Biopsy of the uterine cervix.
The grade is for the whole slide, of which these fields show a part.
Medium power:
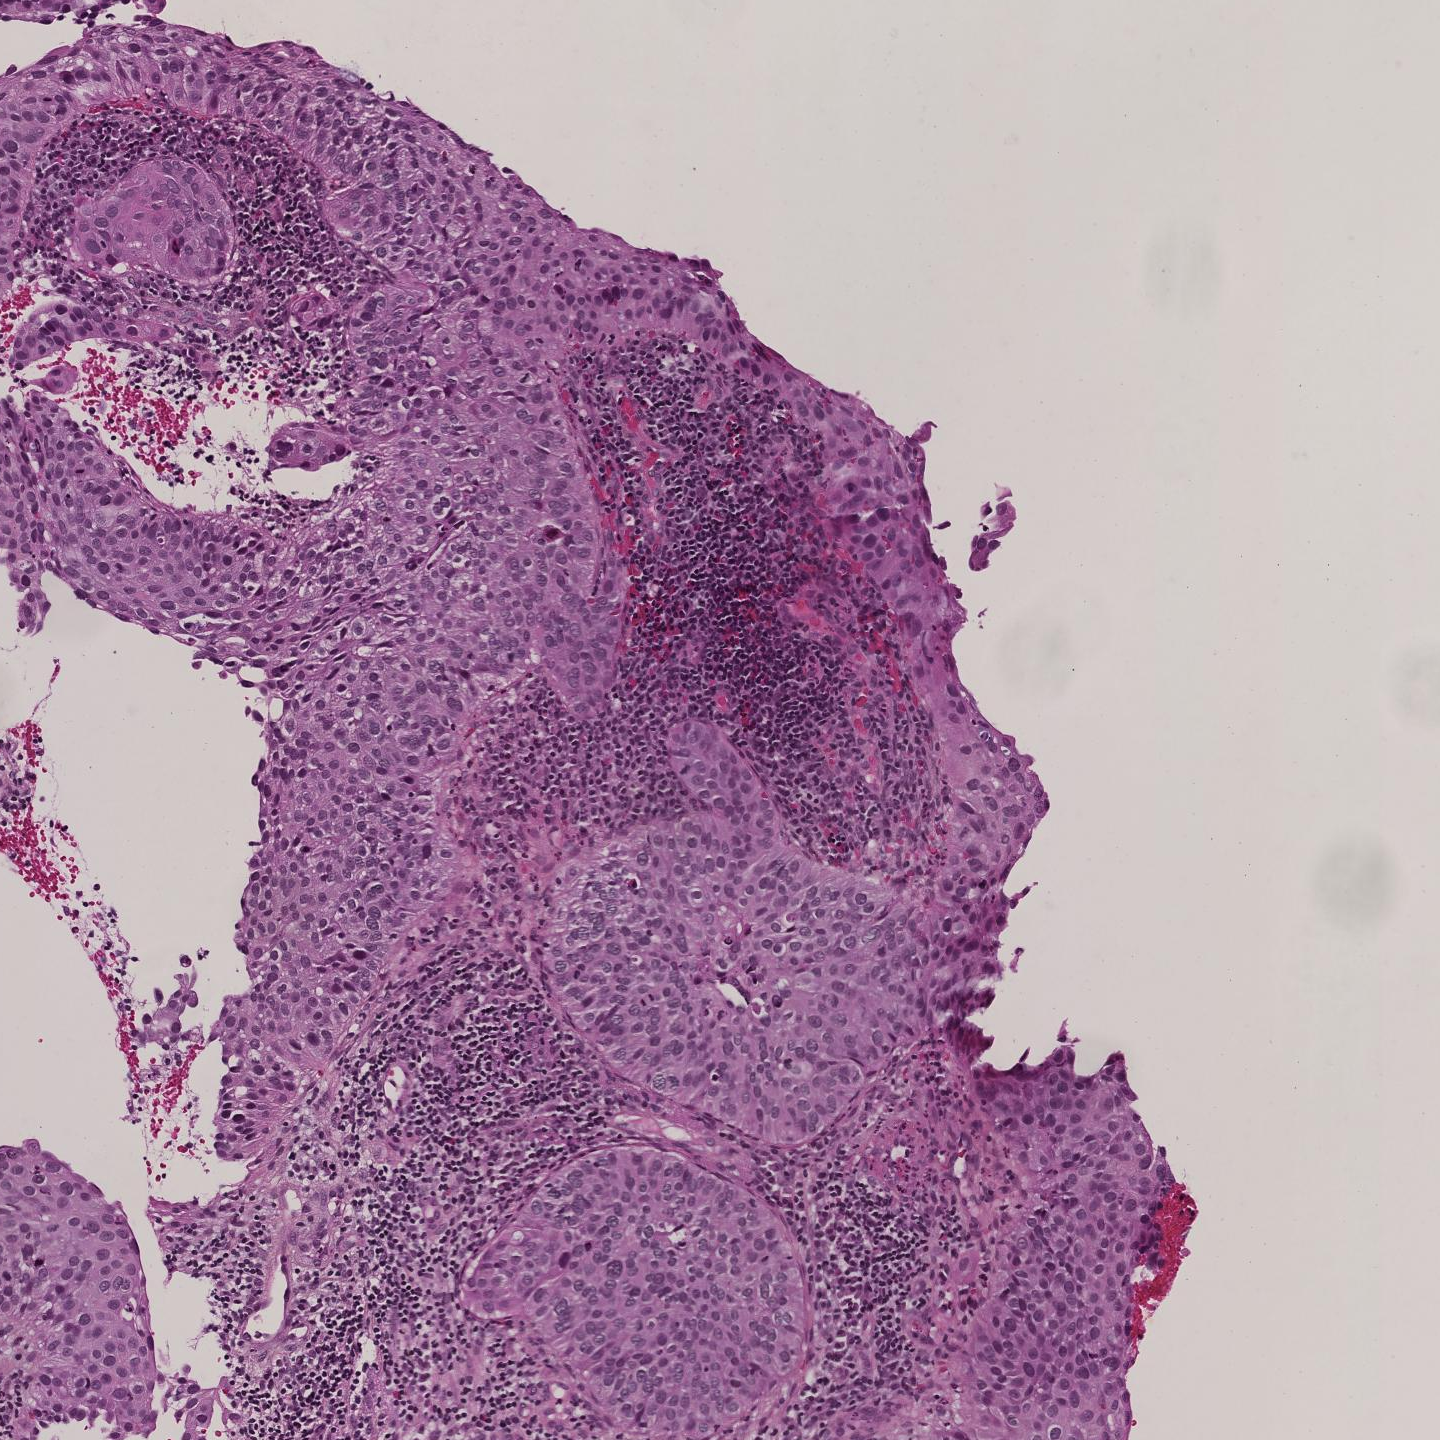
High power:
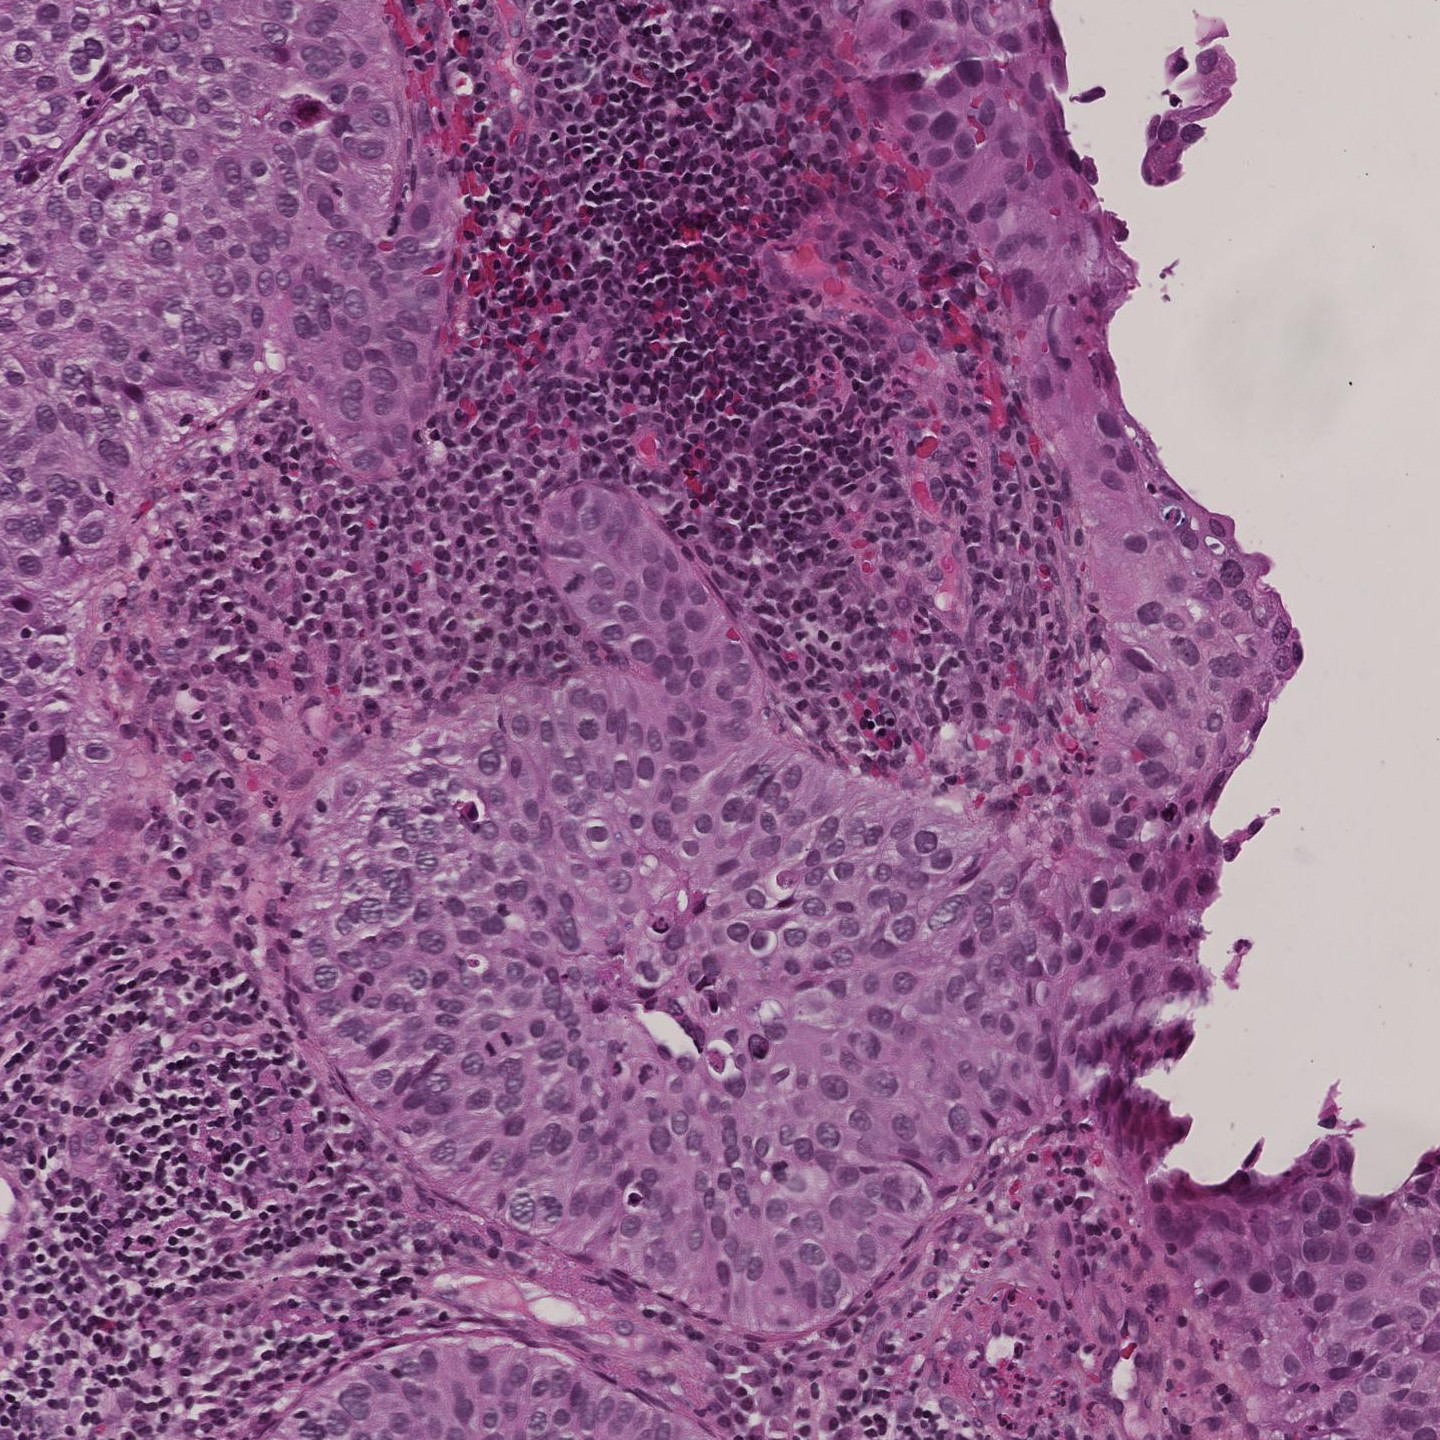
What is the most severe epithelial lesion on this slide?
Slide grade: invasive squamous carcinoma.